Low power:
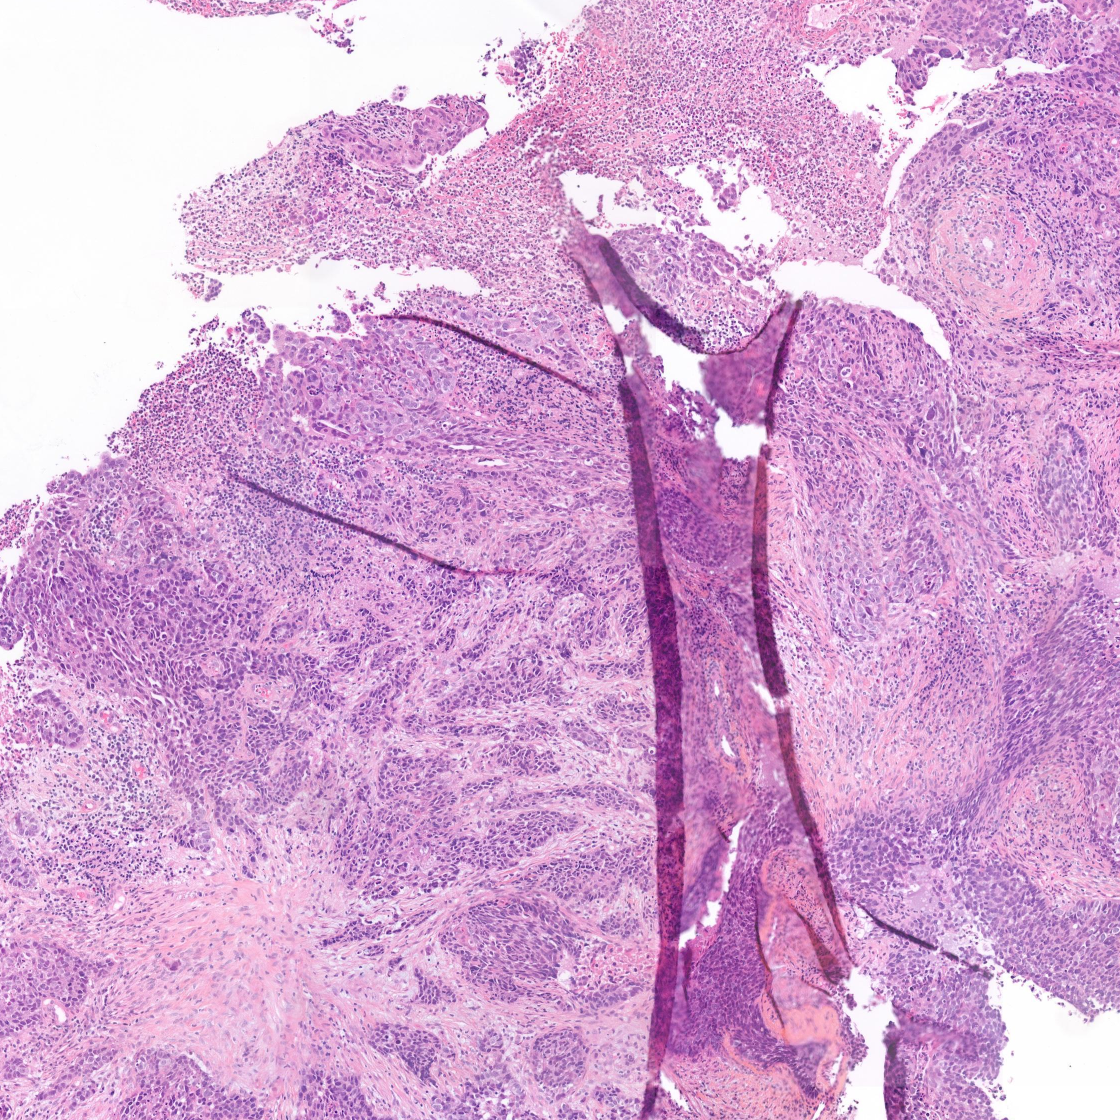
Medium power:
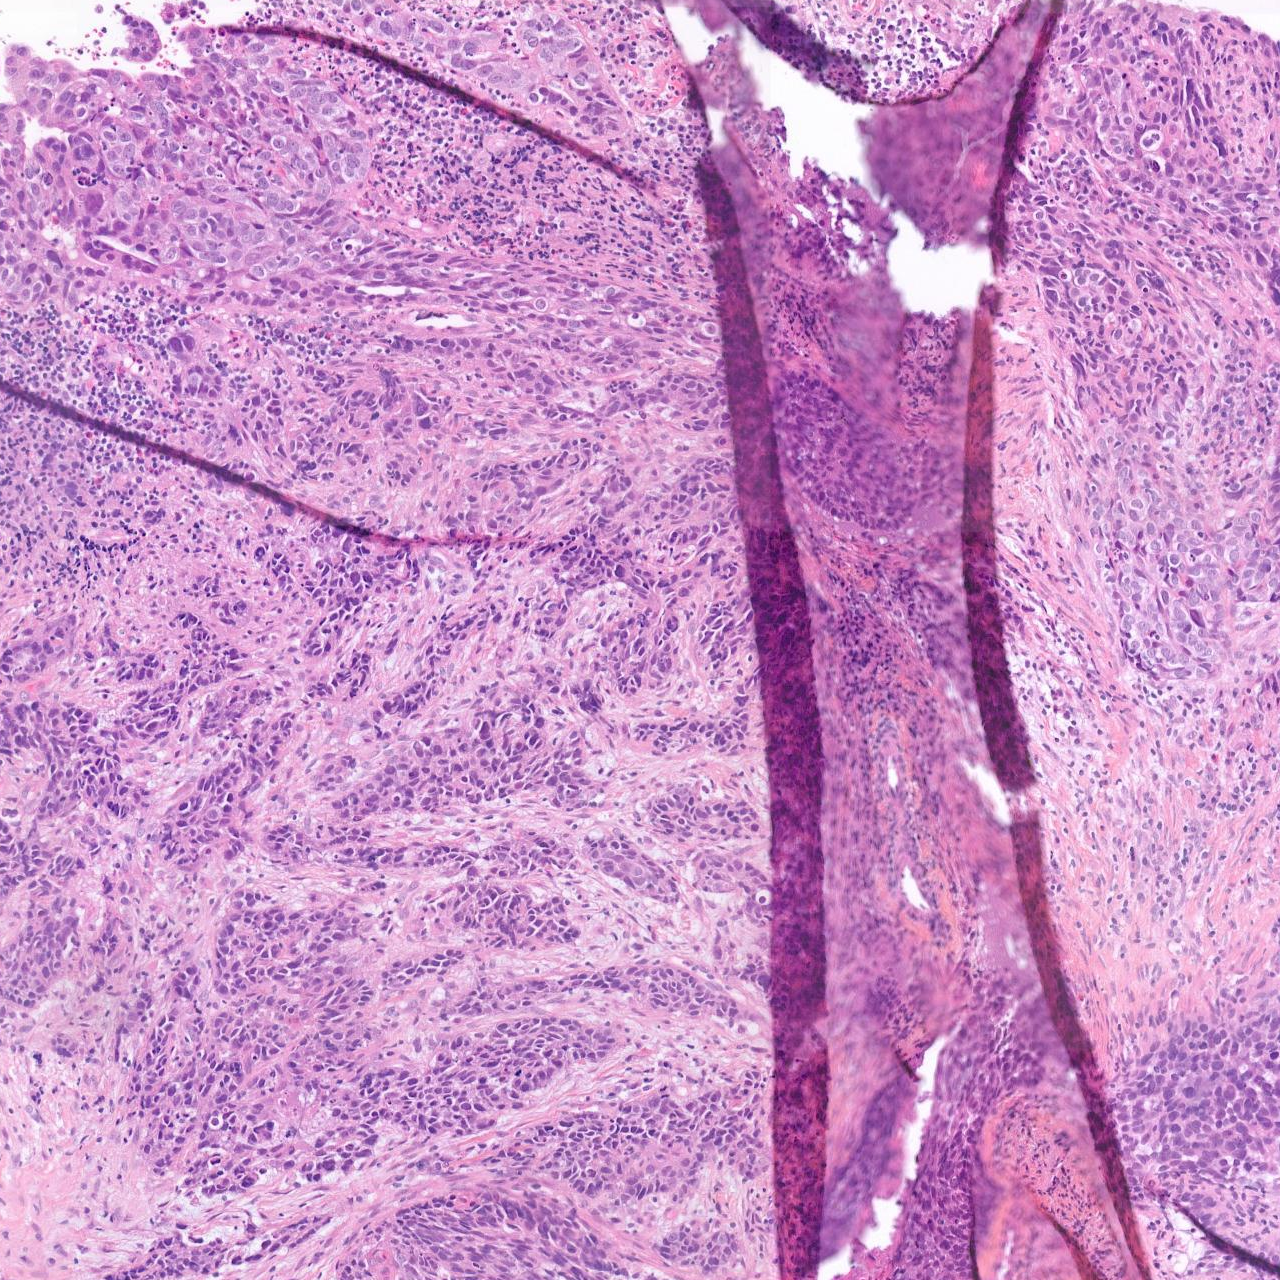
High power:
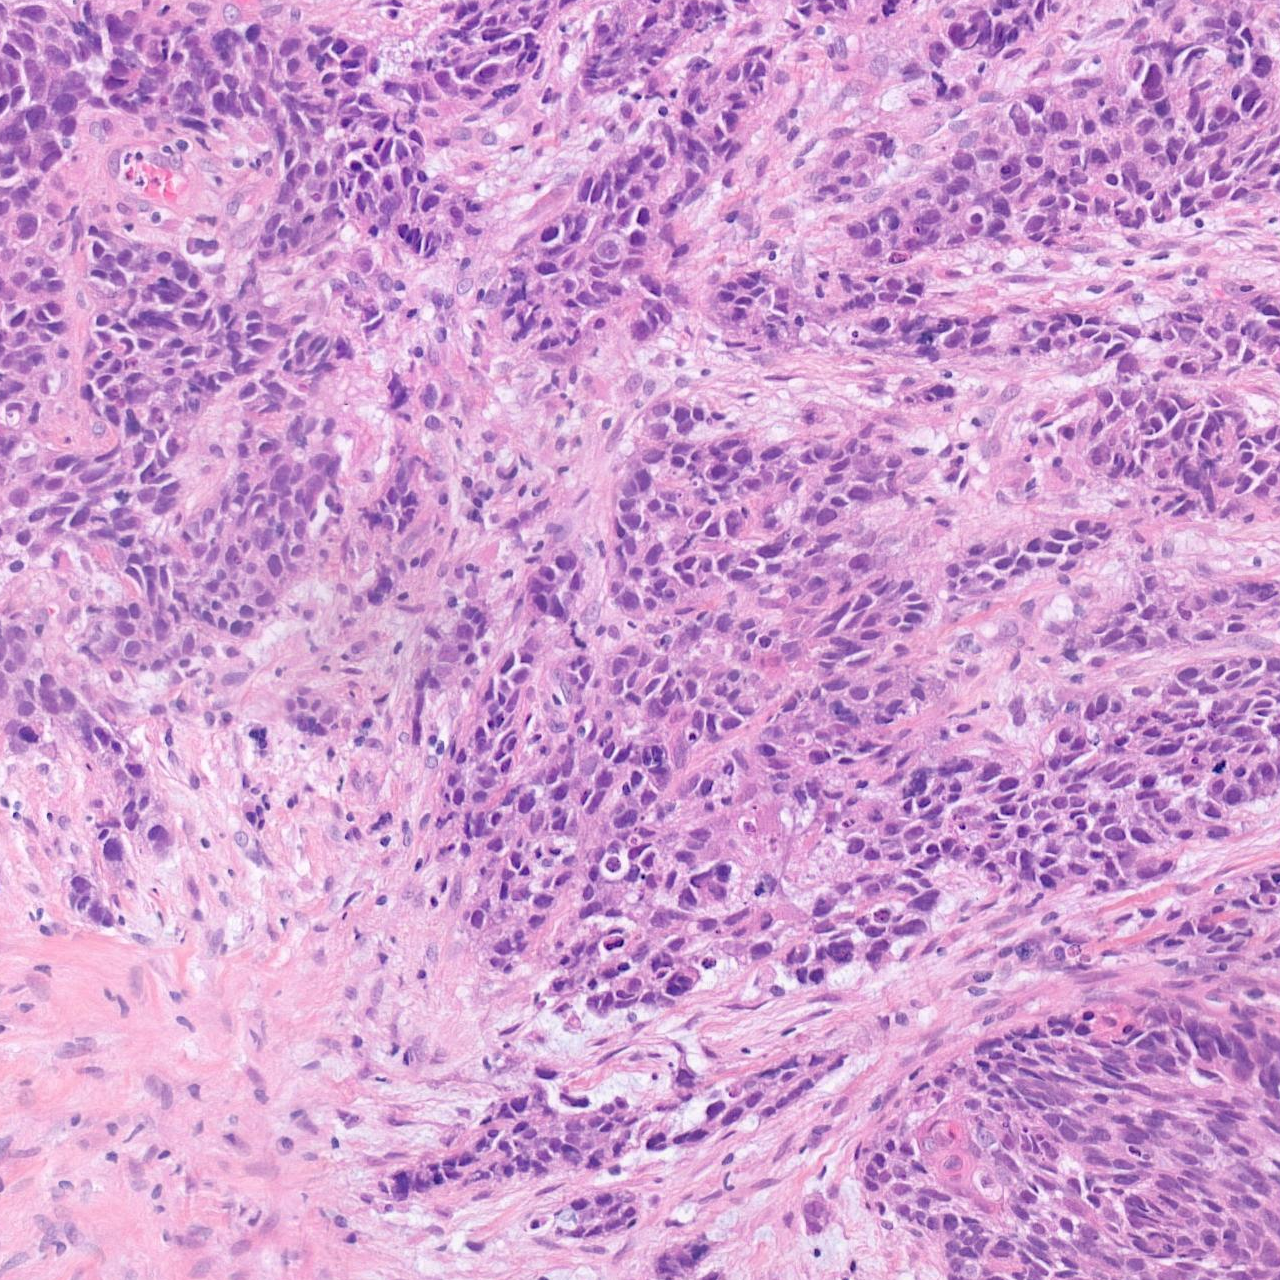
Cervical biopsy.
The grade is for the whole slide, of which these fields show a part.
Invasive cancer (squamous carcinoma).